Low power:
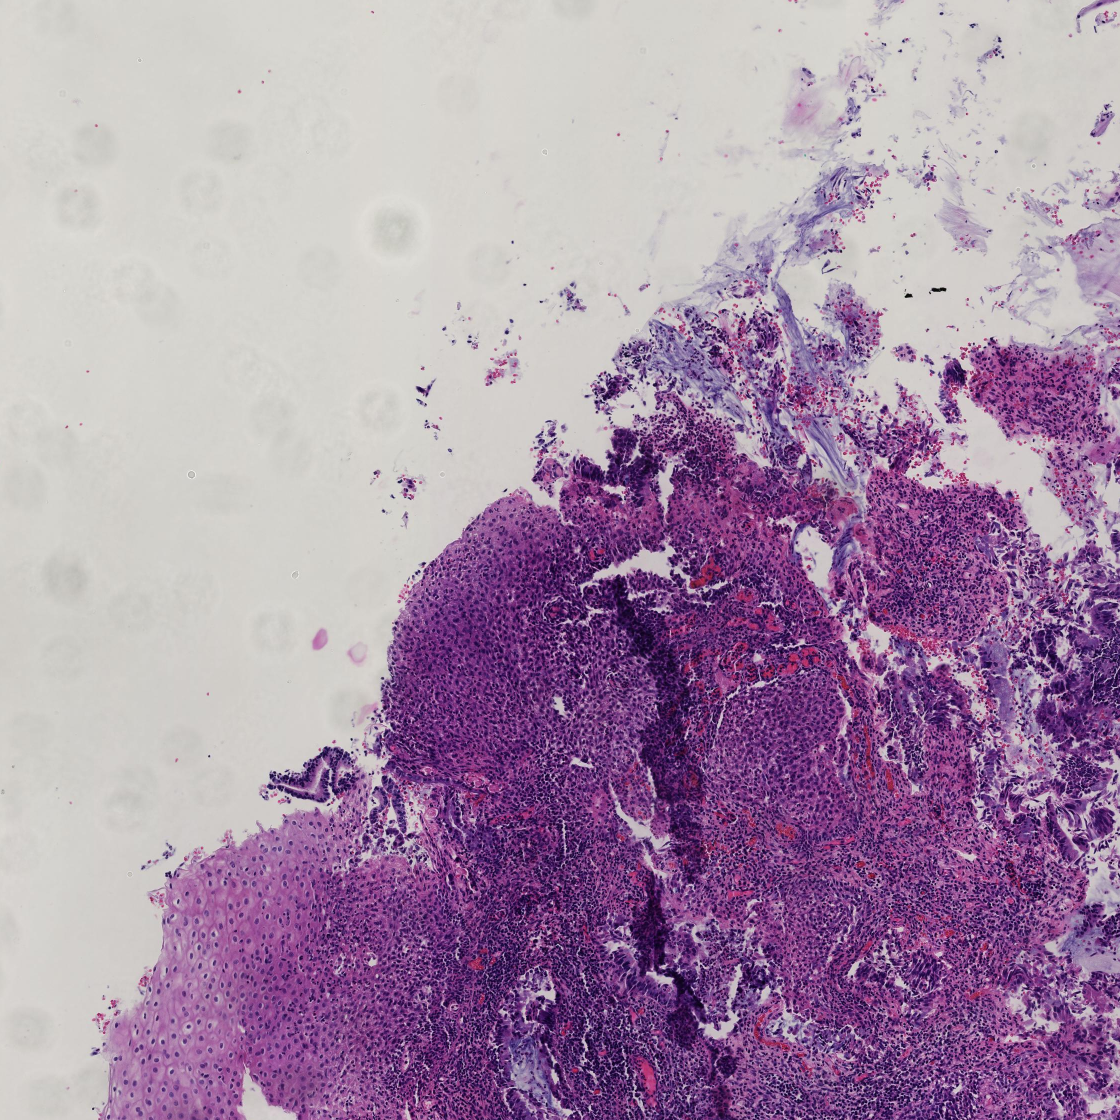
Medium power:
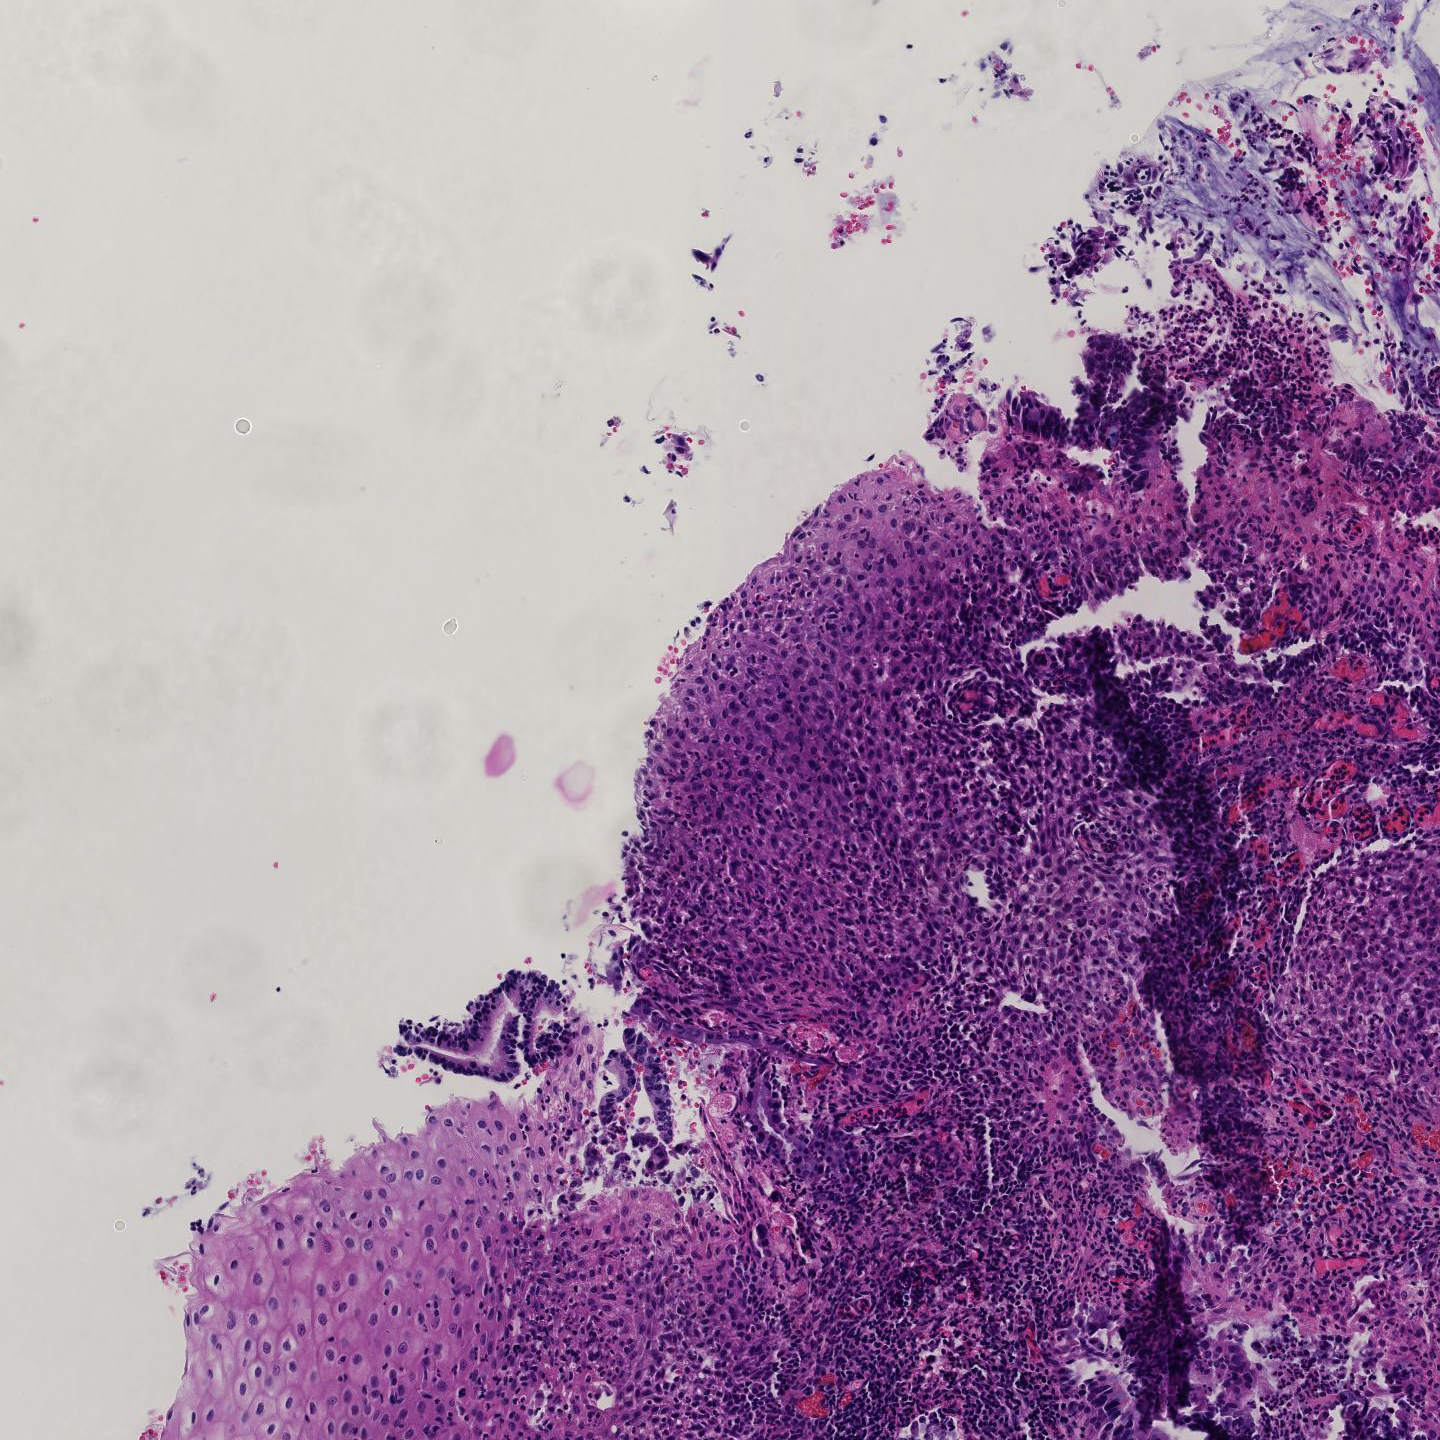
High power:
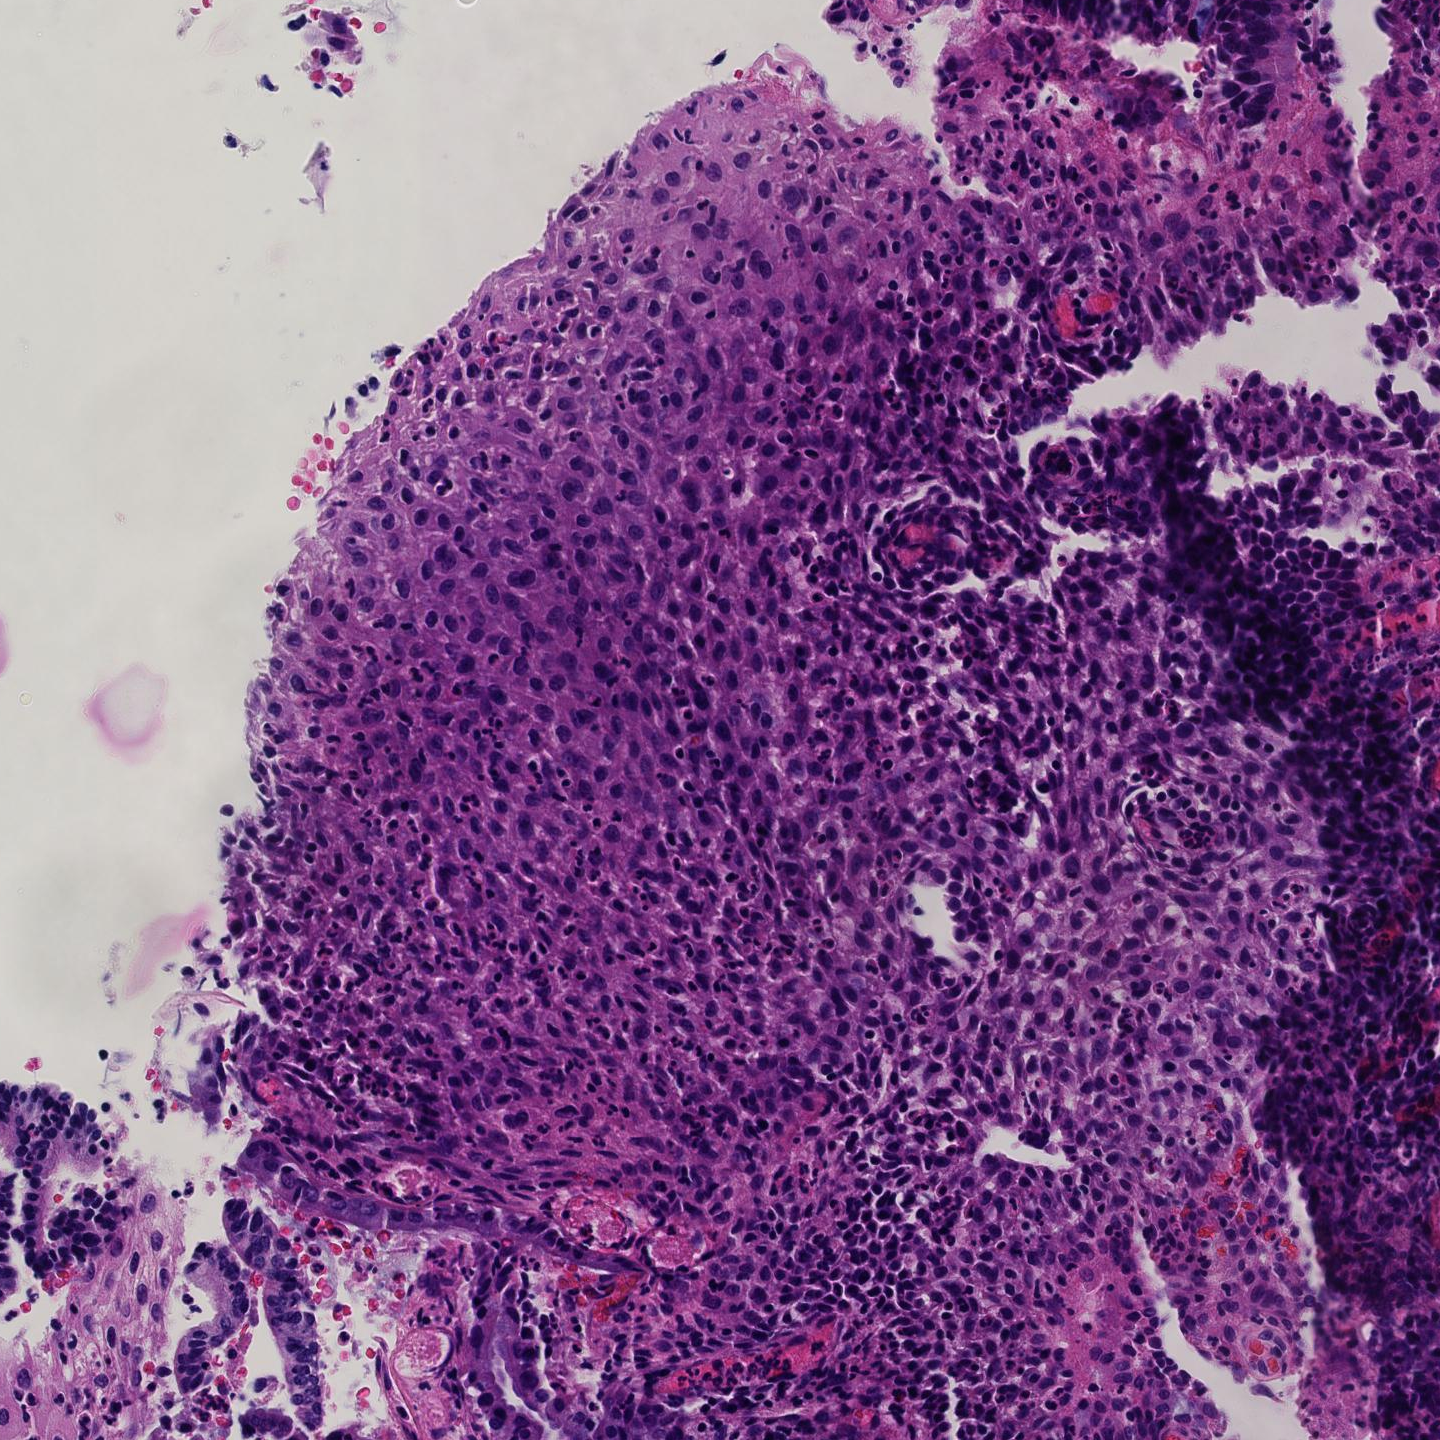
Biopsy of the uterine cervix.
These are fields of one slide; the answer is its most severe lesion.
Most severe finding on the slide: high-grade squamous intraepithelial lesion.